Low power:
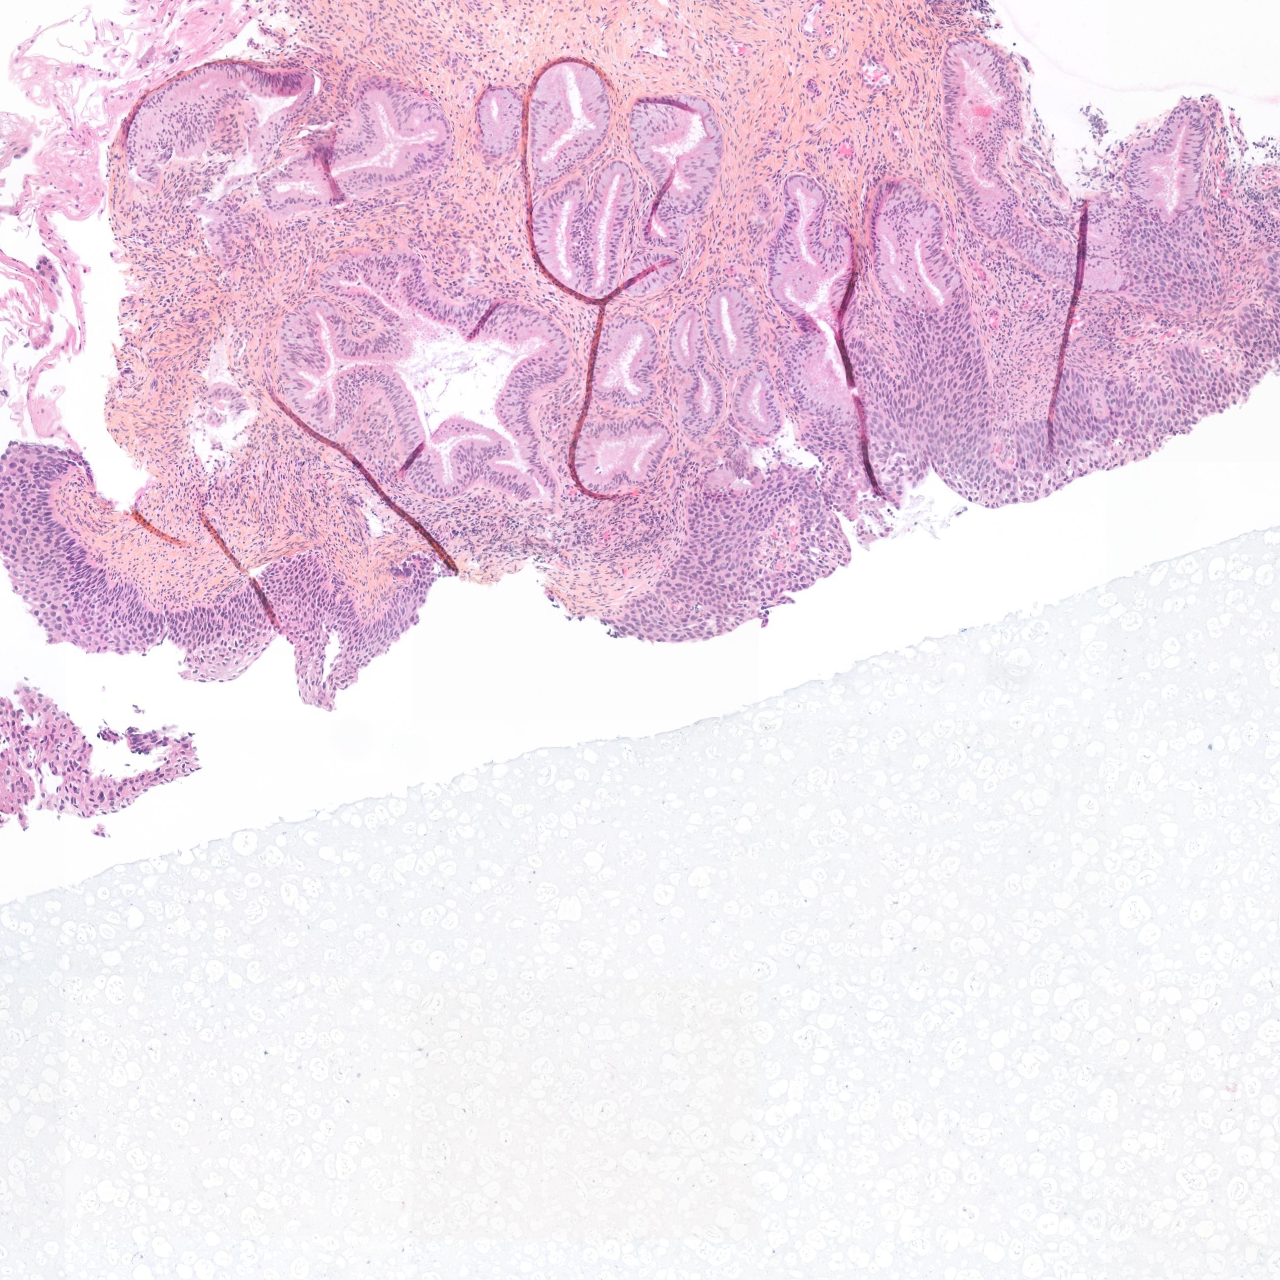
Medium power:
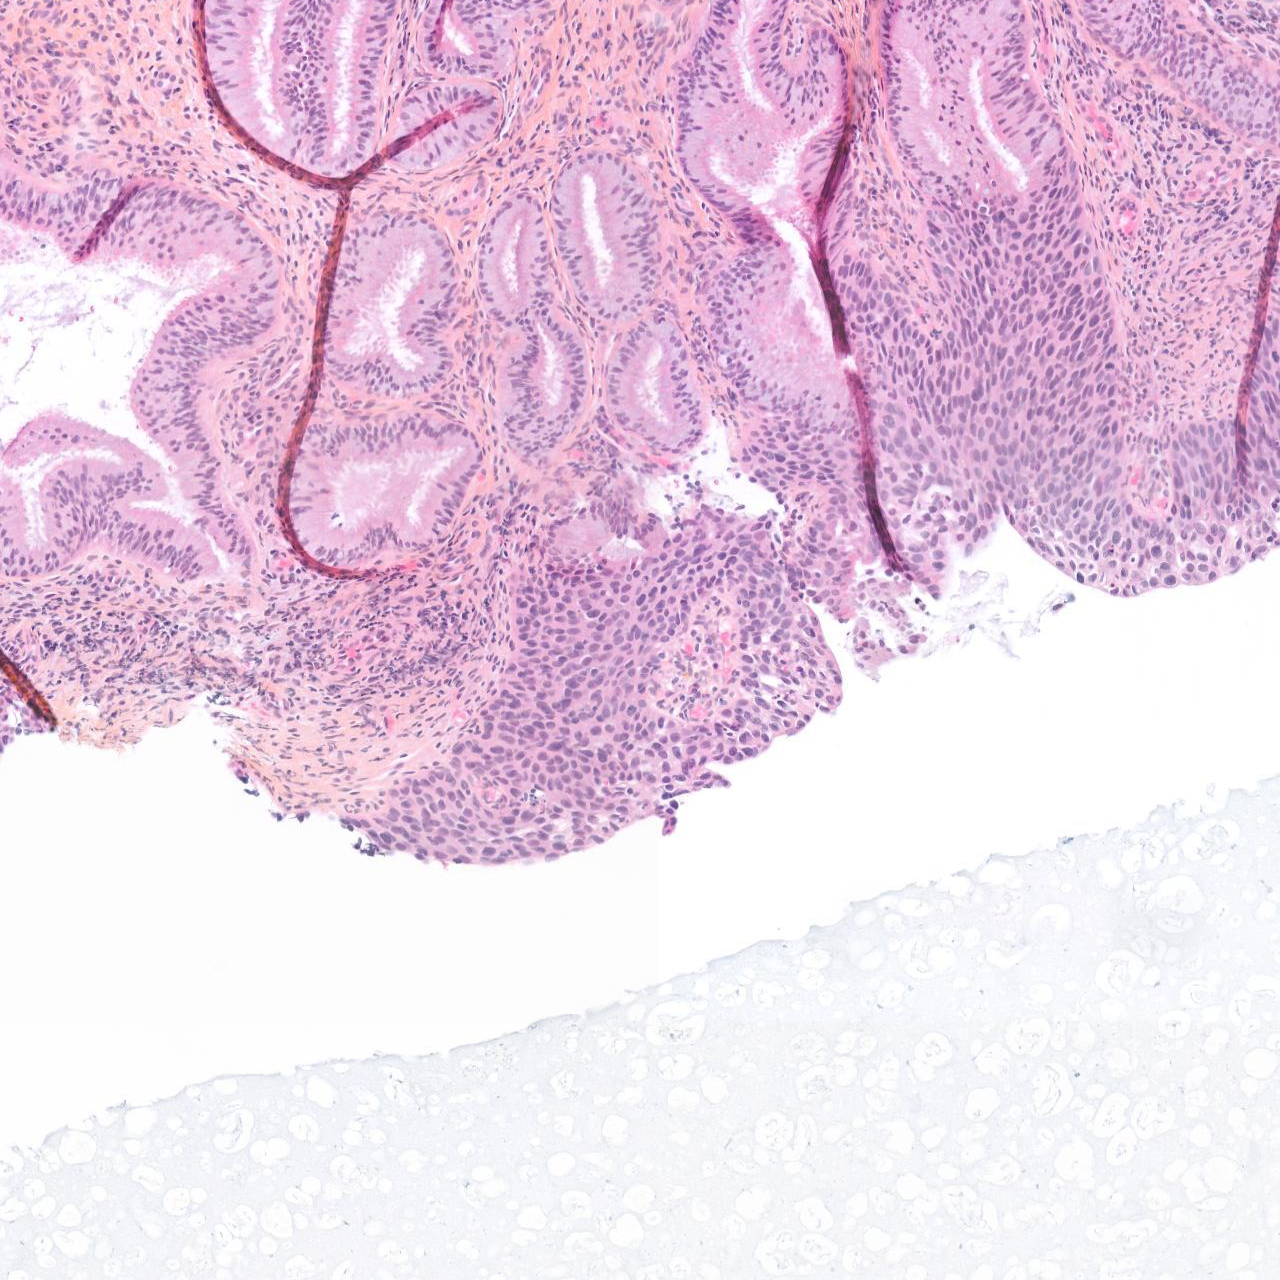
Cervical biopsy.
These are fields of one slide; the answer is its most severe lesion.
Slide grade: HSIL (high-grade squamous intraepithelial lesion).